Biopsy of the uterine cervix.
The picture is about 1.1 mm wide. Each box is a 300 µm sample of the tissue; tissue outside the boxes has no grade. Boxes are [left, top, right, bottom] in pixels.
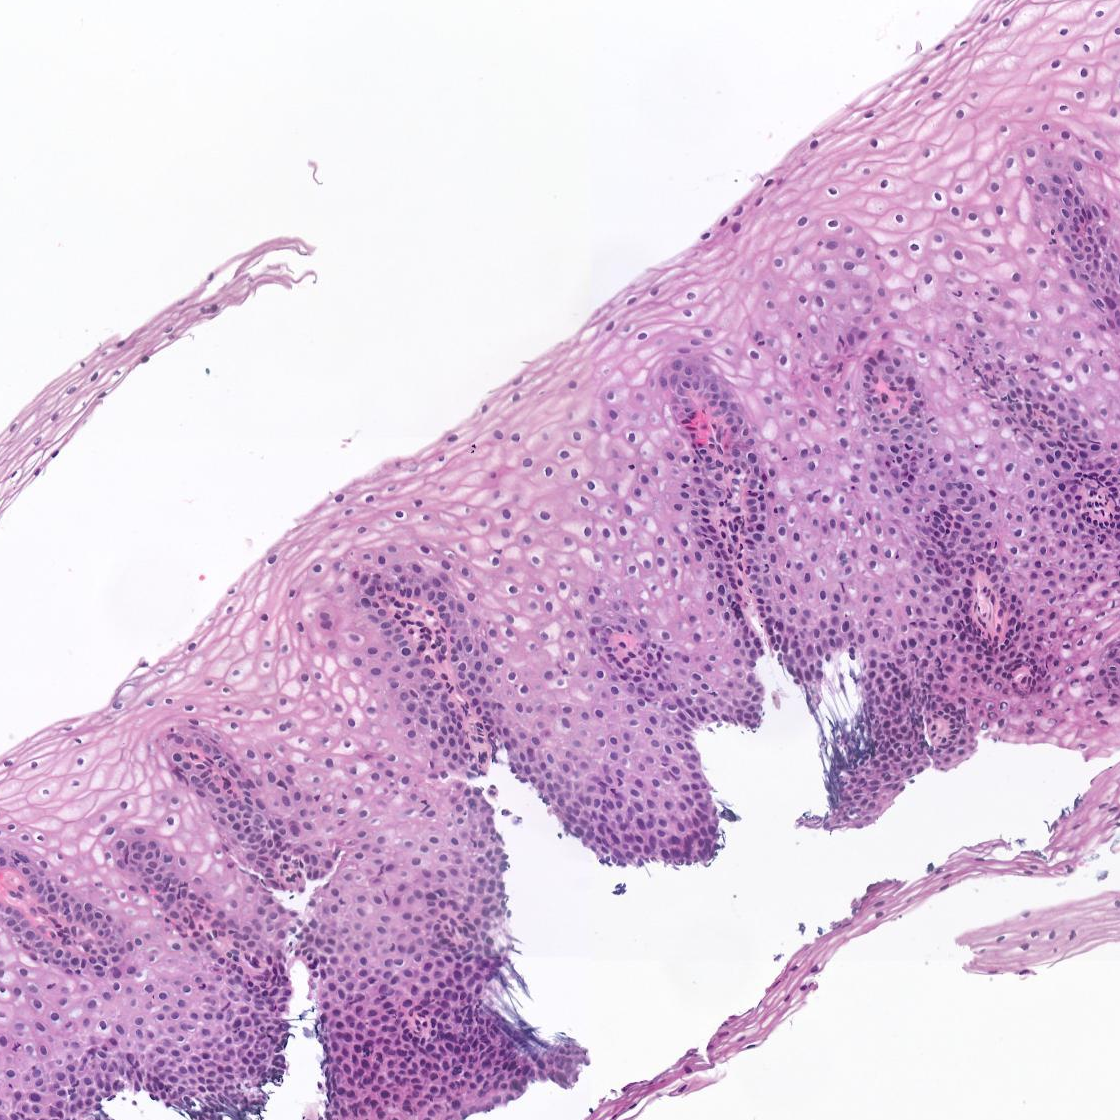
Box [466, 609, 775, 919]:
Benign (normal or subnormal).